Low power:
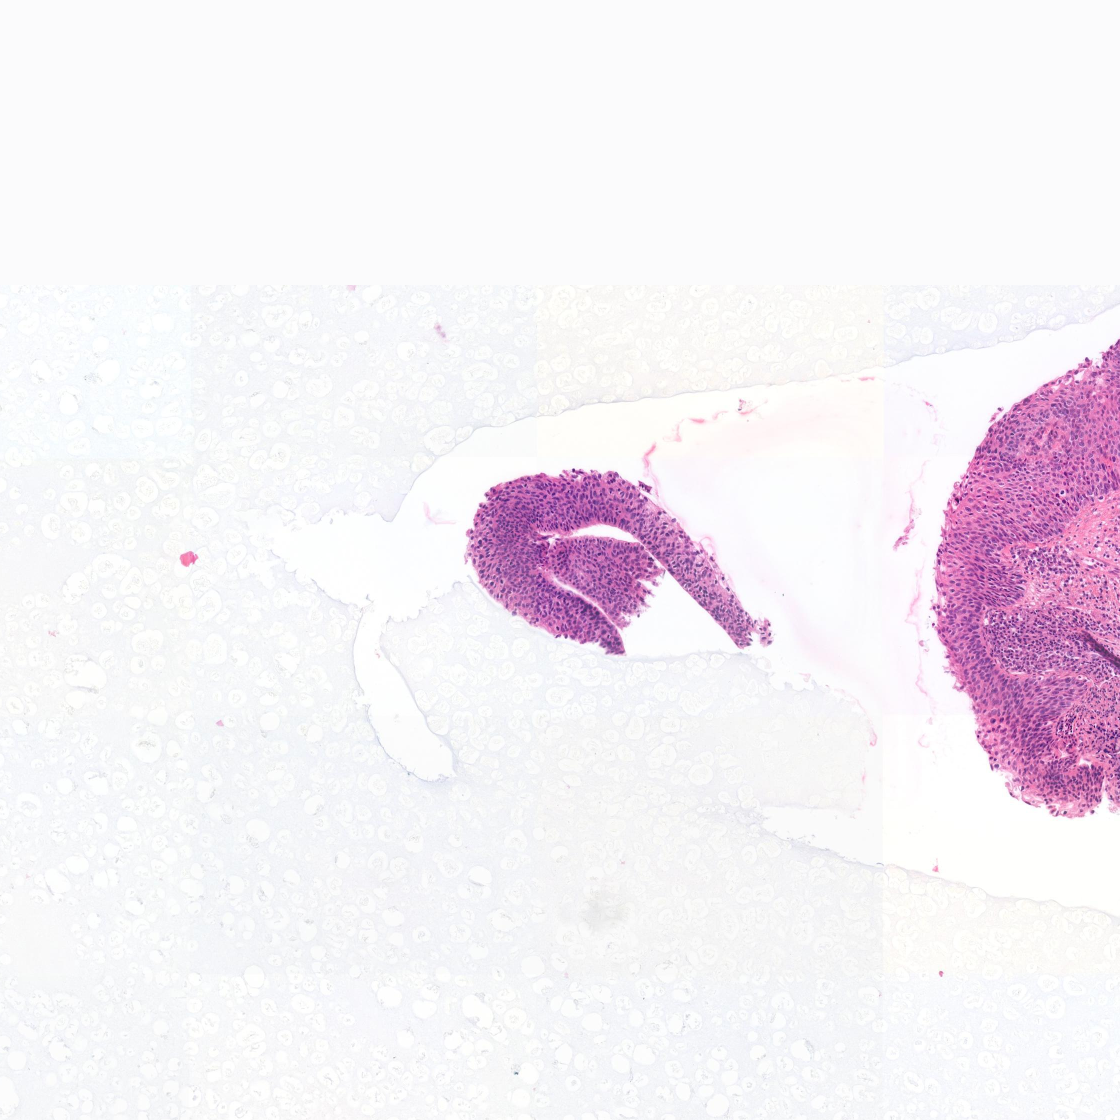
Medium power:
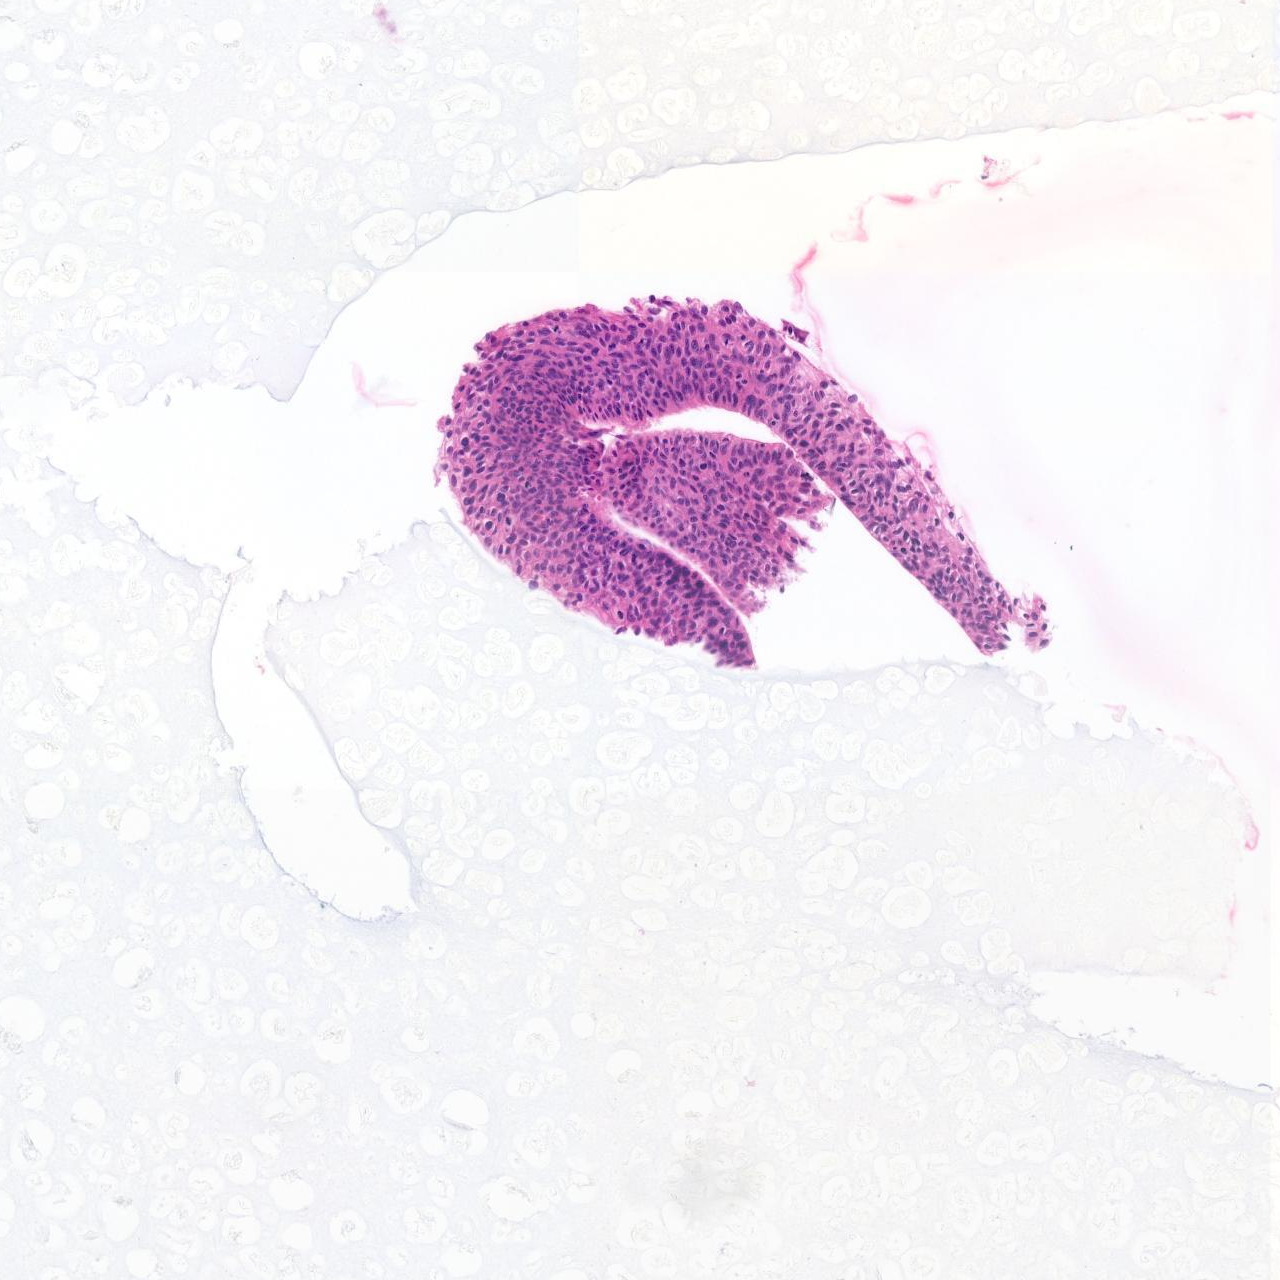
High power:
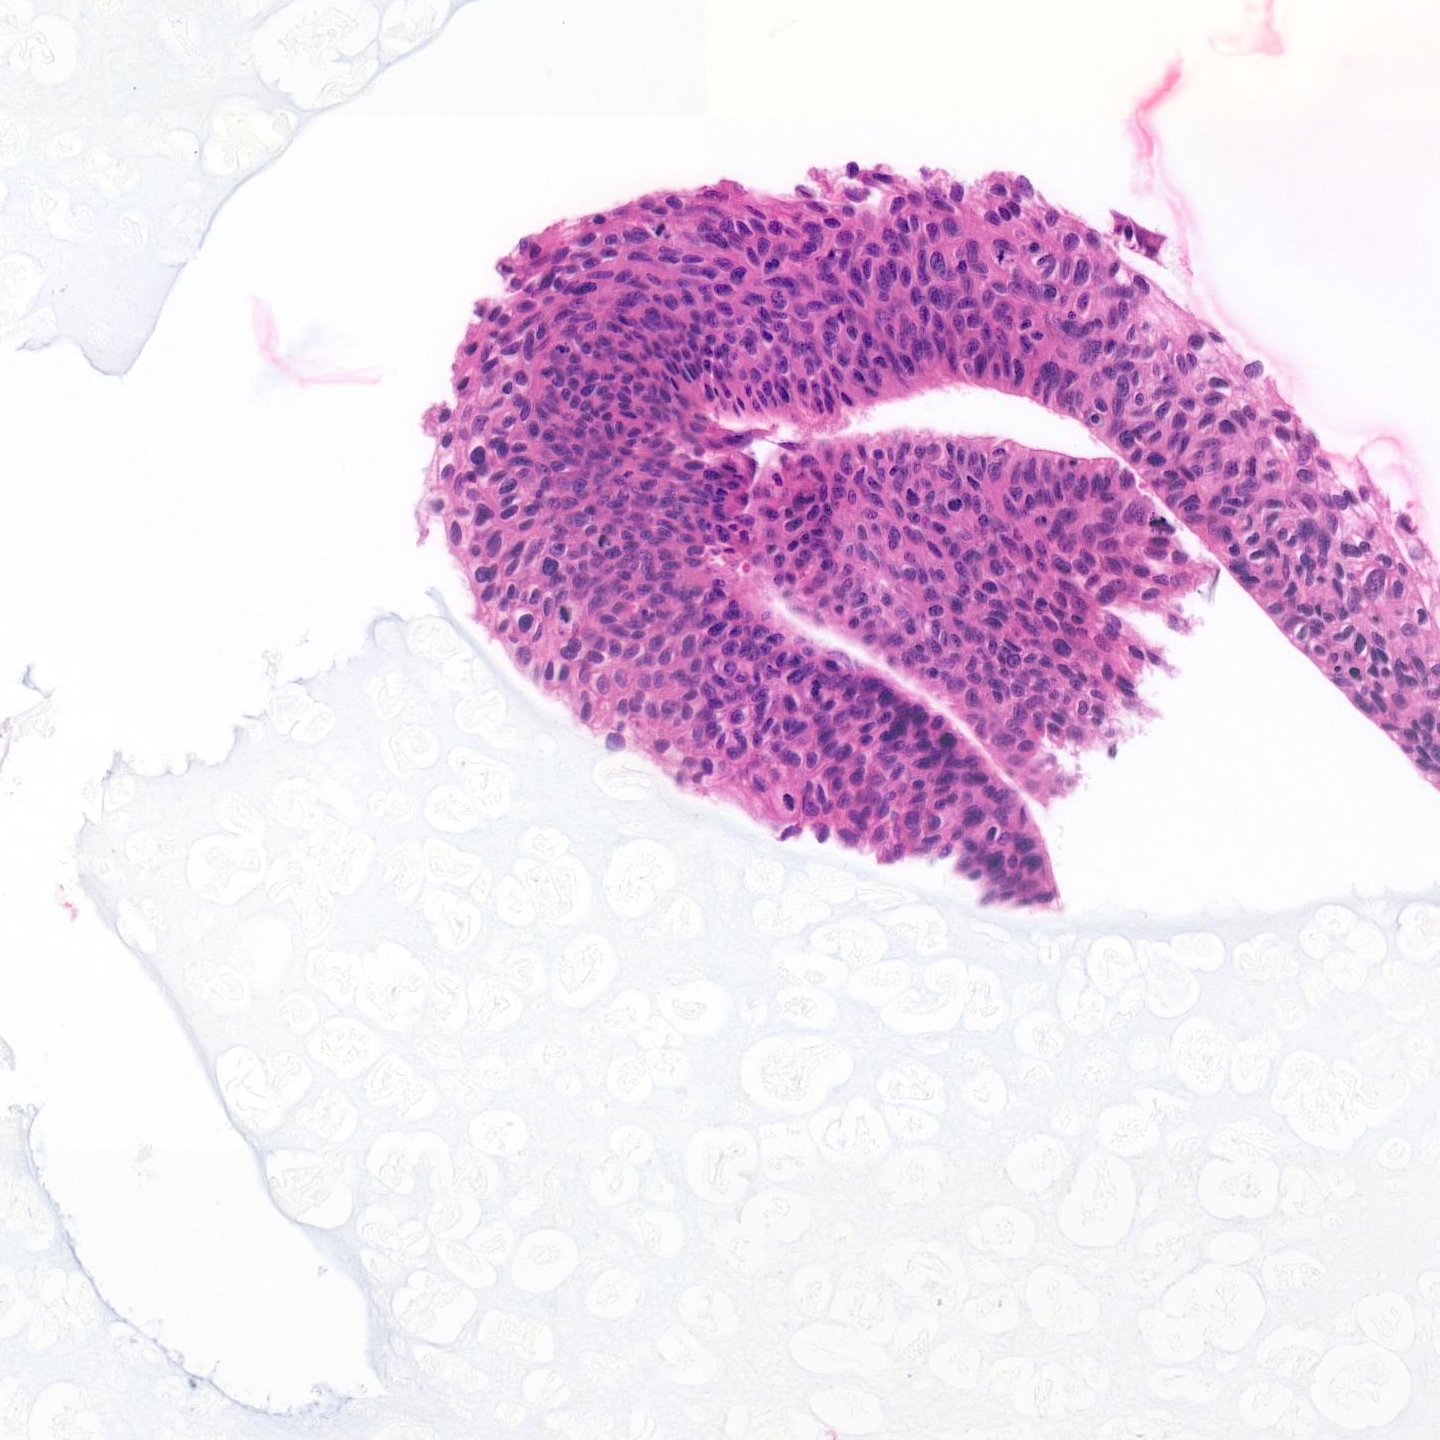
Cervical biopsy.
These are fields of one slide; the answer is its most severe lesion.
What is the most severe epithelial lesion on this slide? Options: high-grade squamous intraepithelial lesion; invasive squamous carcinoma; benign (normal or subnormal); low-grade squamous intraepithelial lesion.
High-grade squamous intraepithelial lesion.